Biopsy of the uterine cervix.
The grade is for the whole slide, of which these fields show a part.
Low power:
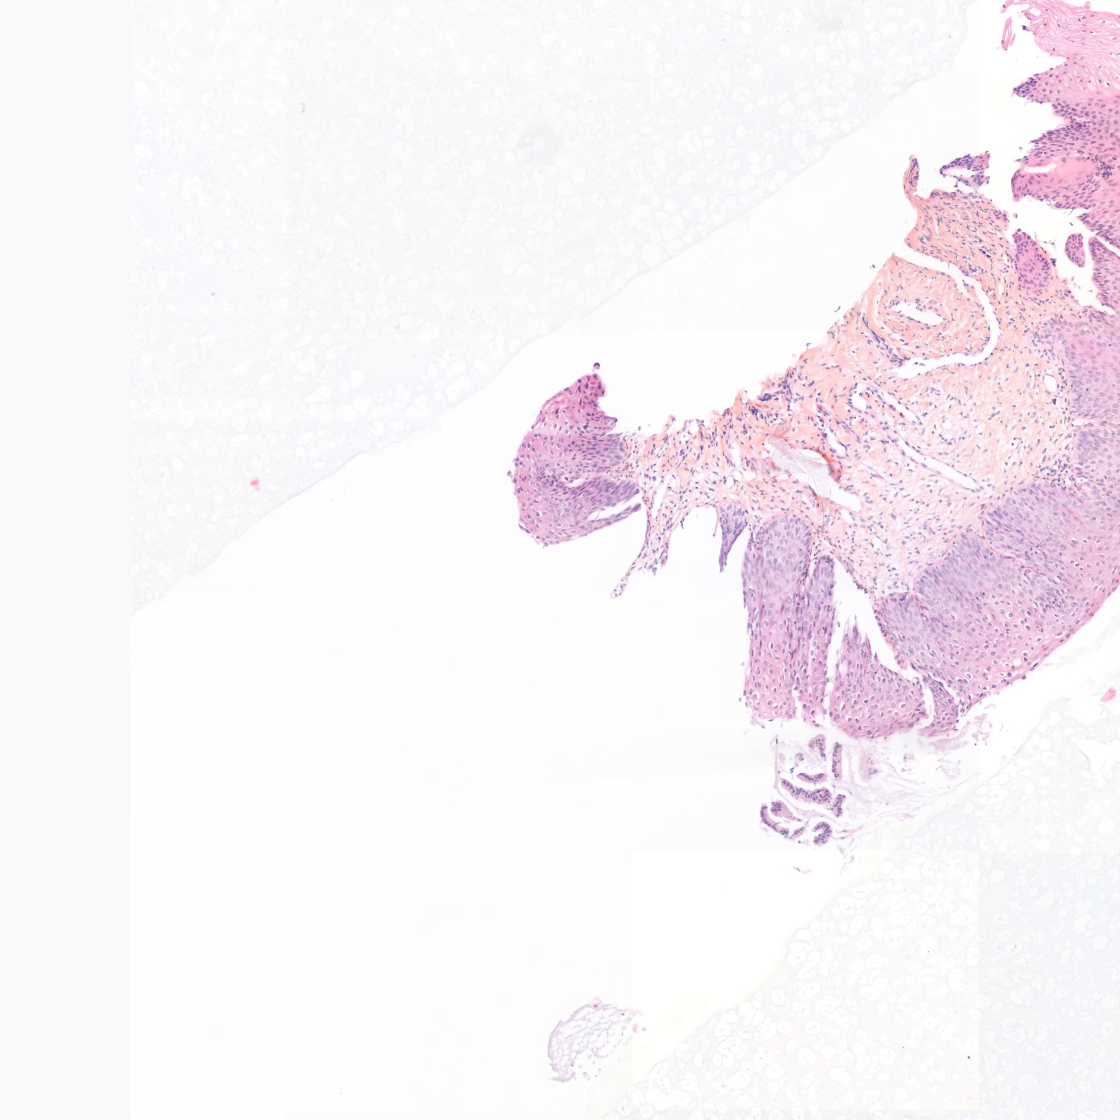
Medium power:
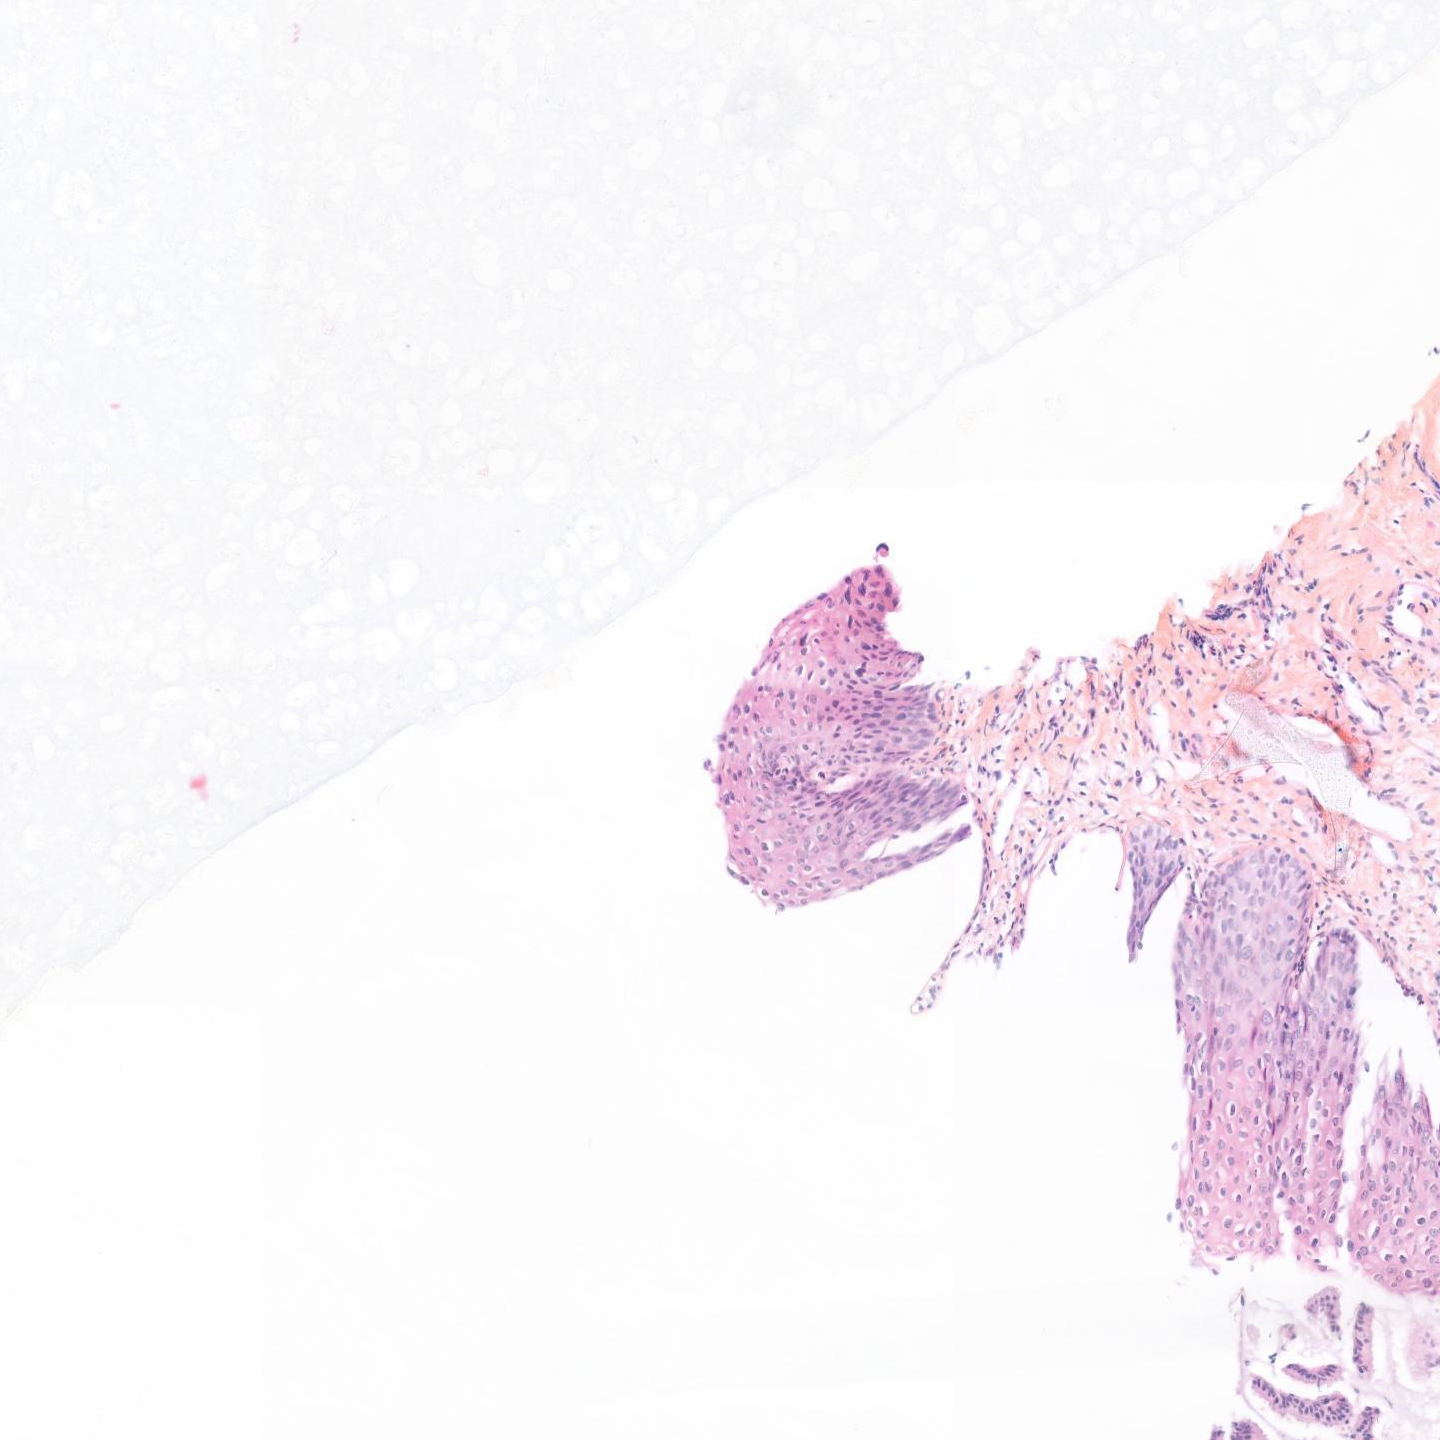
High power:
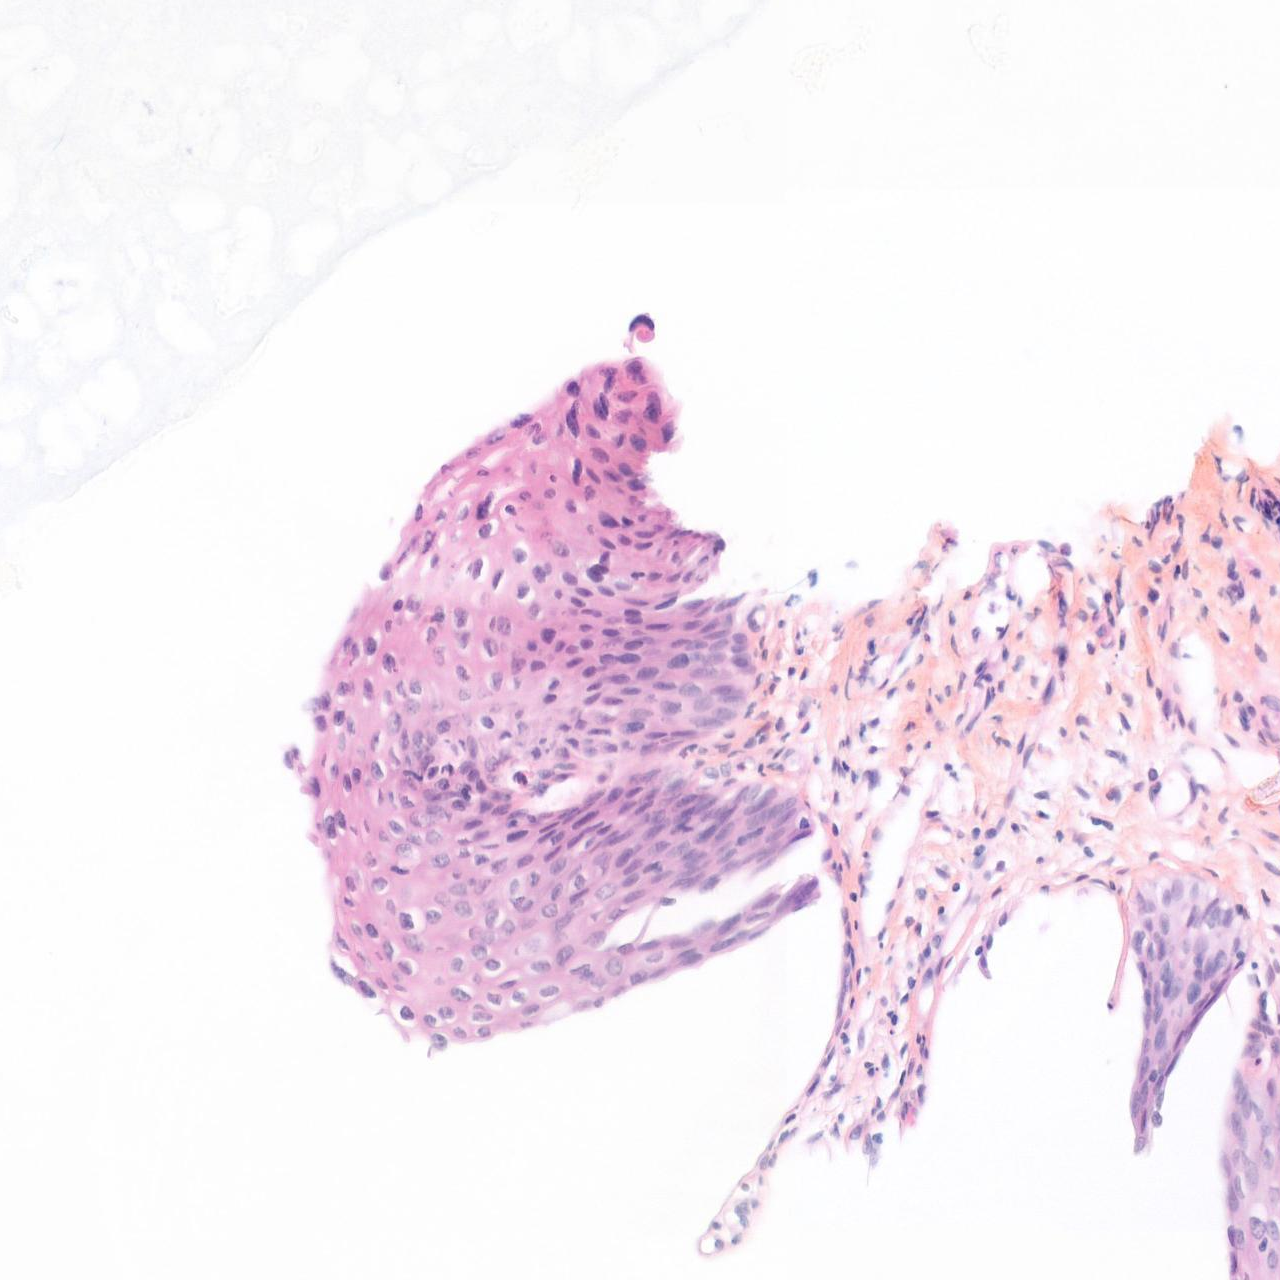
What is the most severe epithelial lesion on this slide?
HSIL (high-grade squamous intraepithelial lesion).